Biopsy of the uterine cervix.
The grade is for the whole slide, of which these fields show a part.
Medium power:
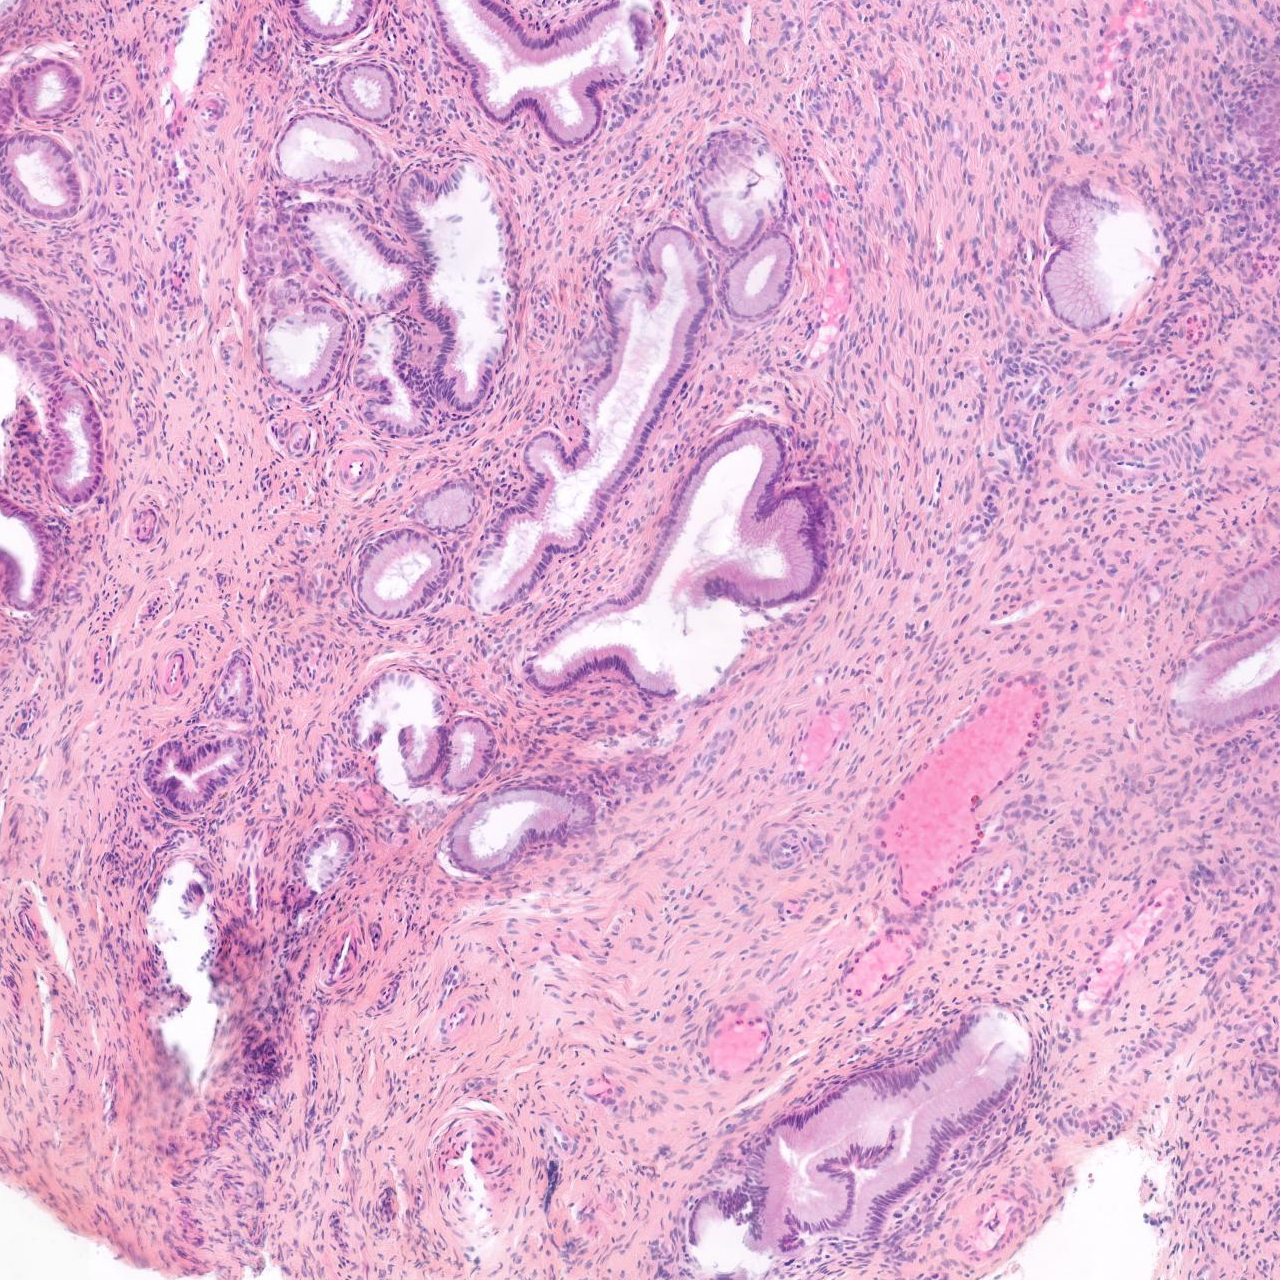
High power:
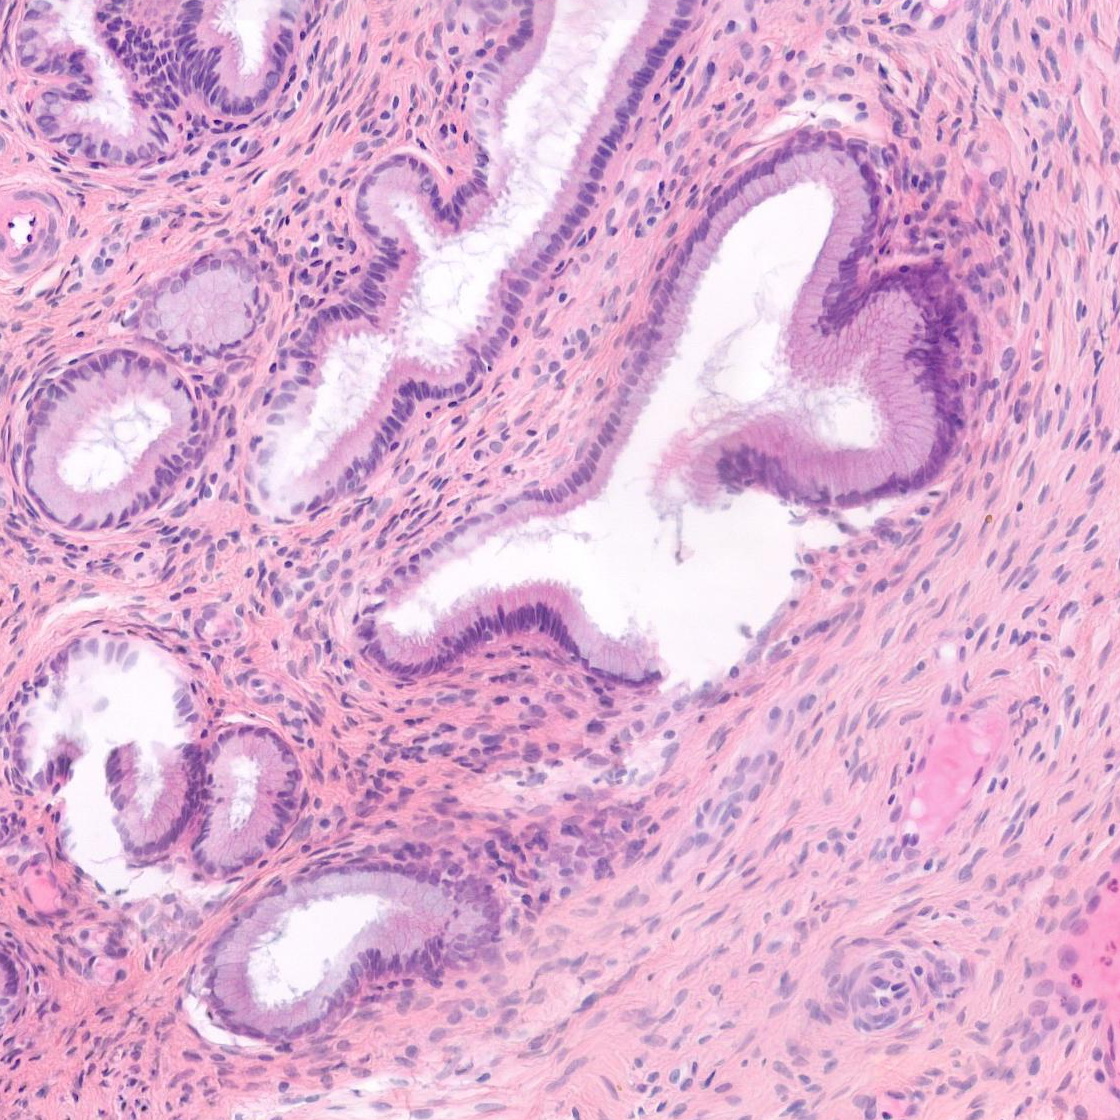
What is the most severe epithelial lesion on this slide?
Benign (normal or subnormal).